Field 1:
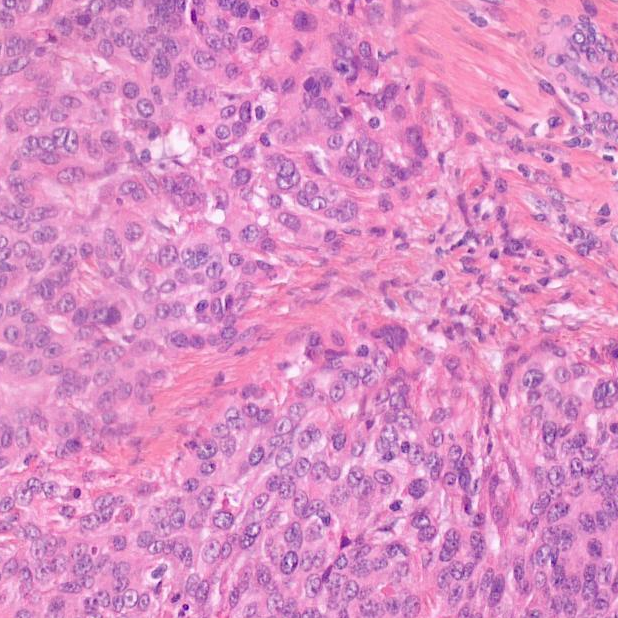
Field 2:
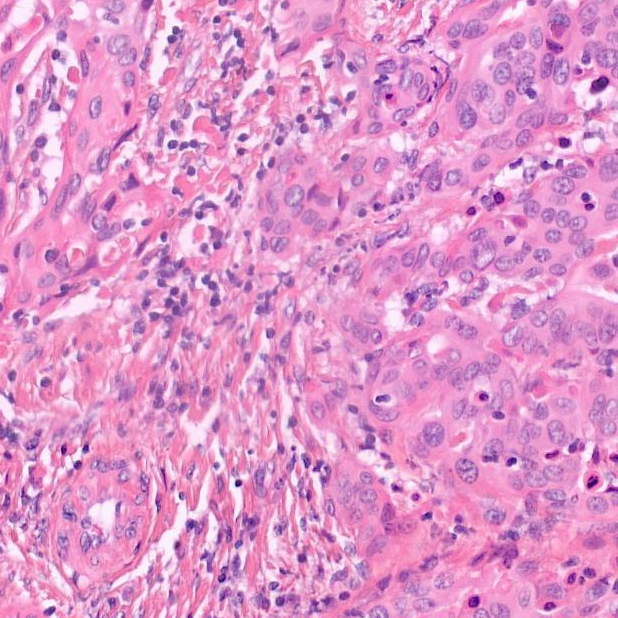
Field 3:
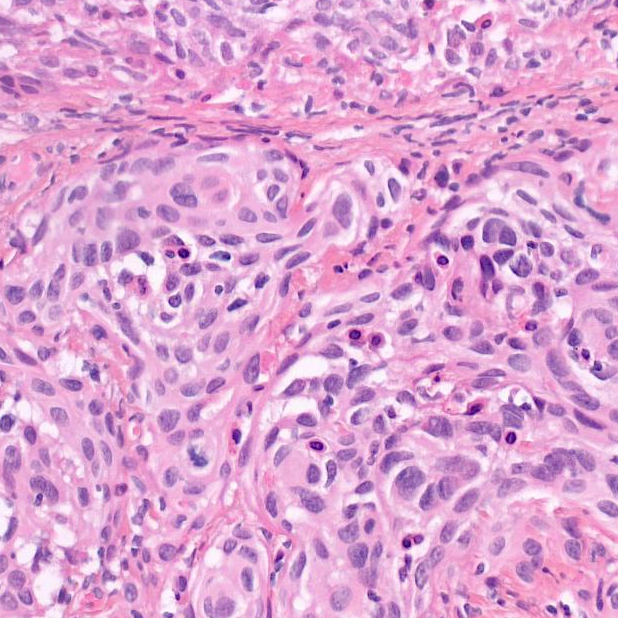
Biopsy of the uterine cervix.
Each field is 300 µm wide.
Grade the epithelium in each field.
Field 1: invasive cancer (squamous carcinoma).
Field 2: invasive cancer (squamous carcinoma).
Field 3: invasive cancer (squamous carcinoma).